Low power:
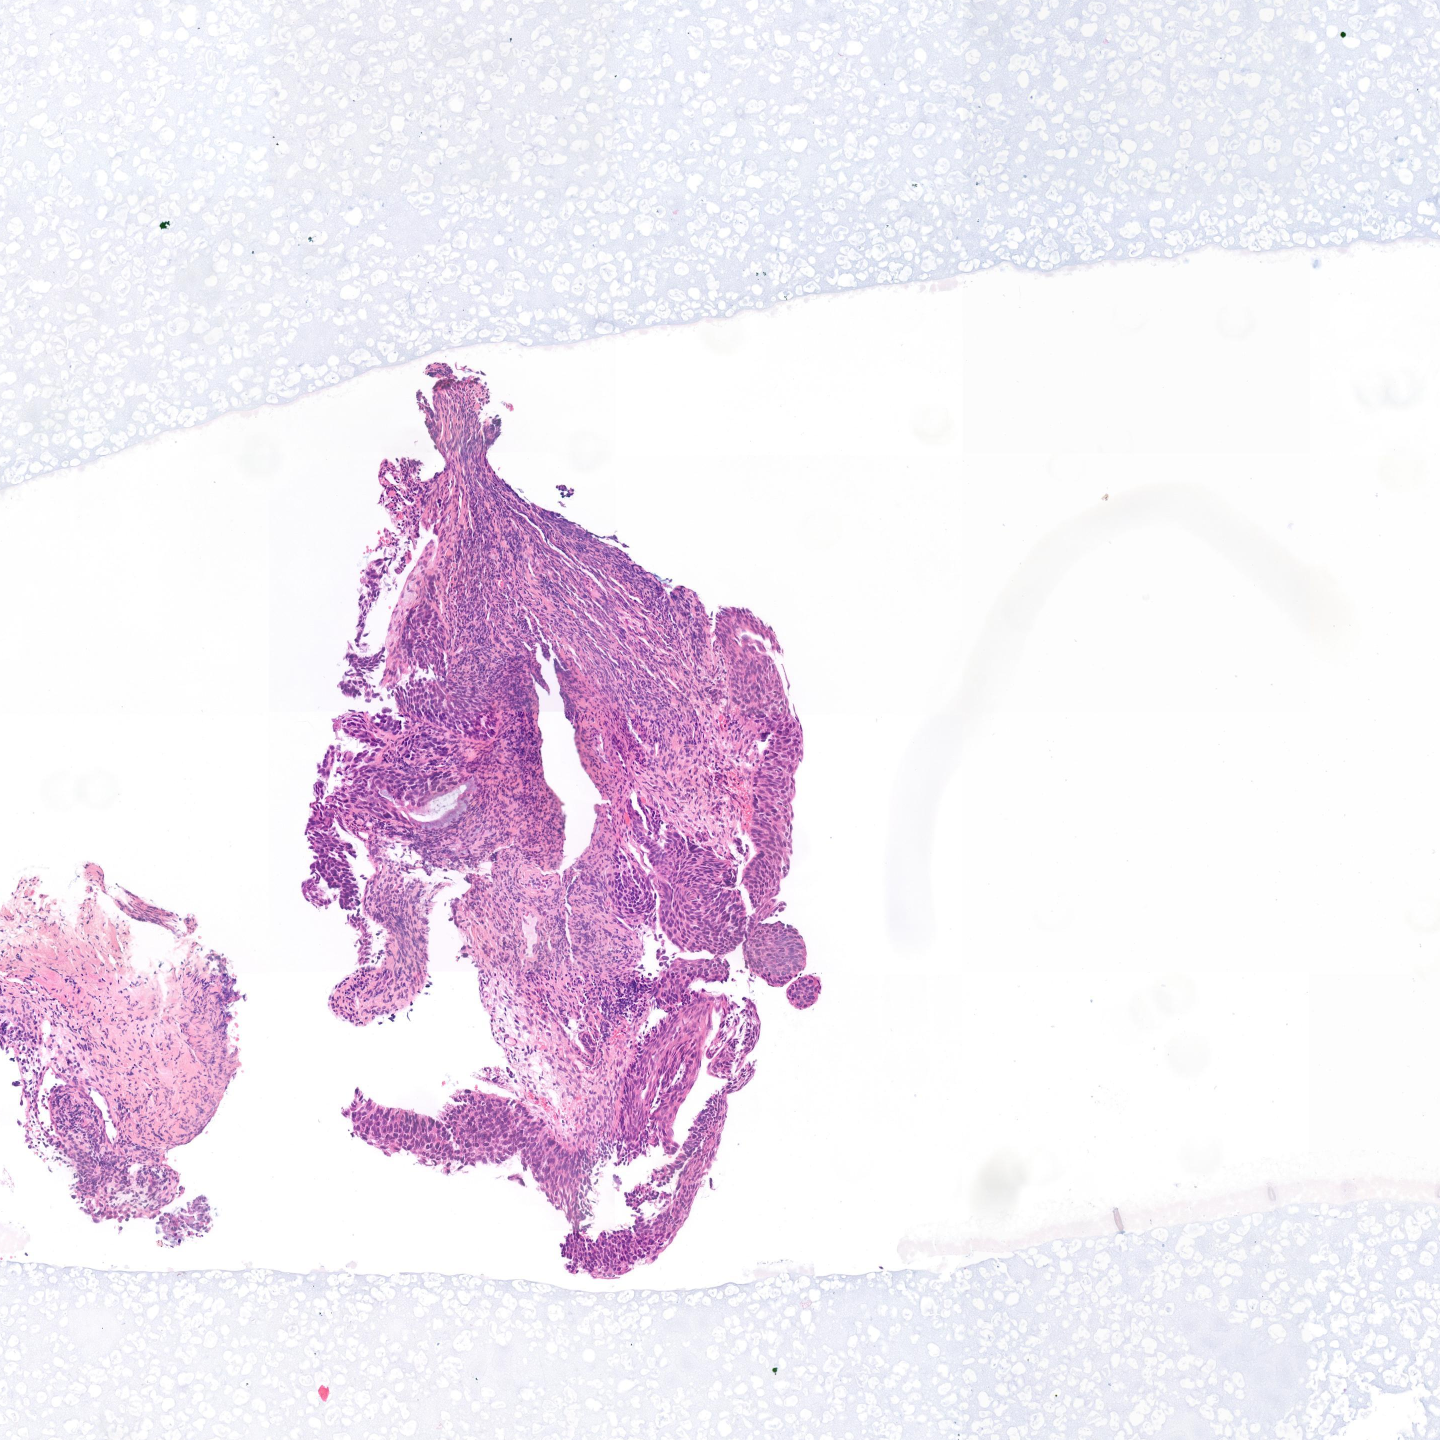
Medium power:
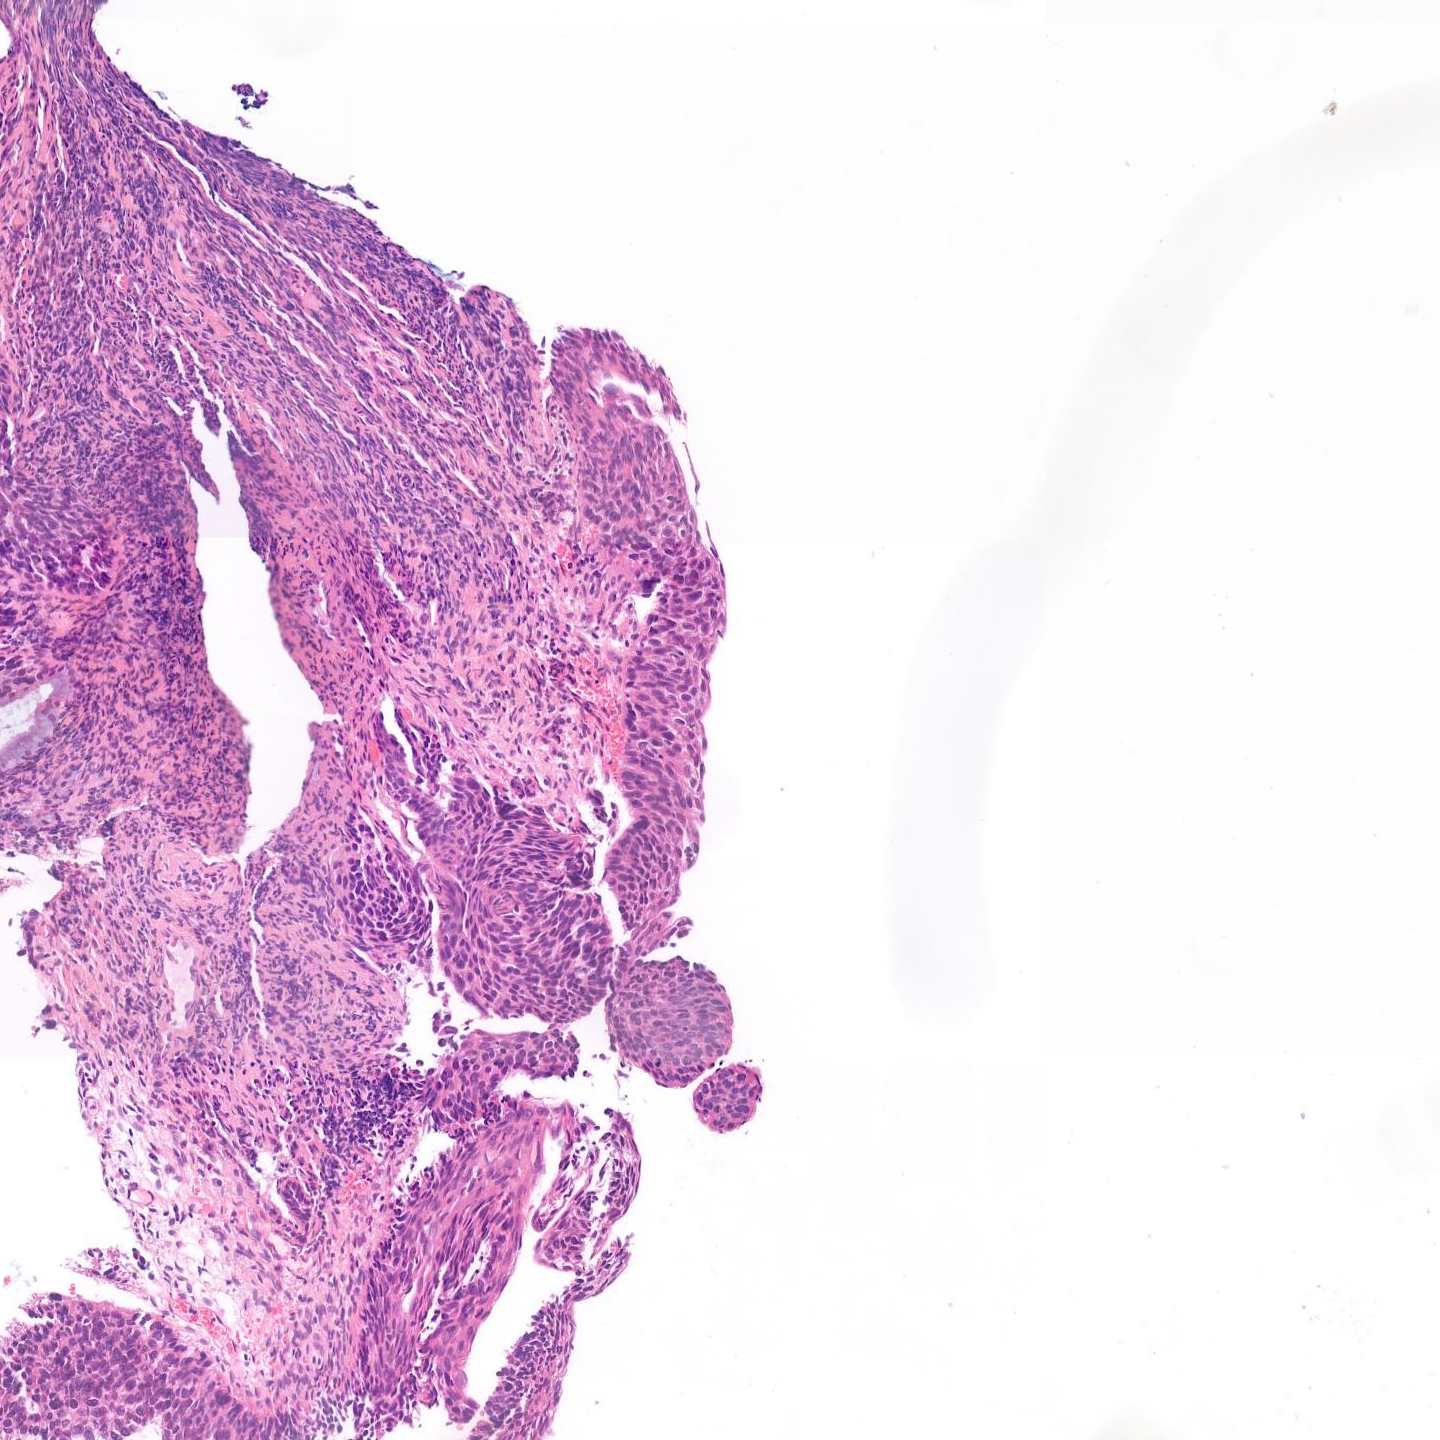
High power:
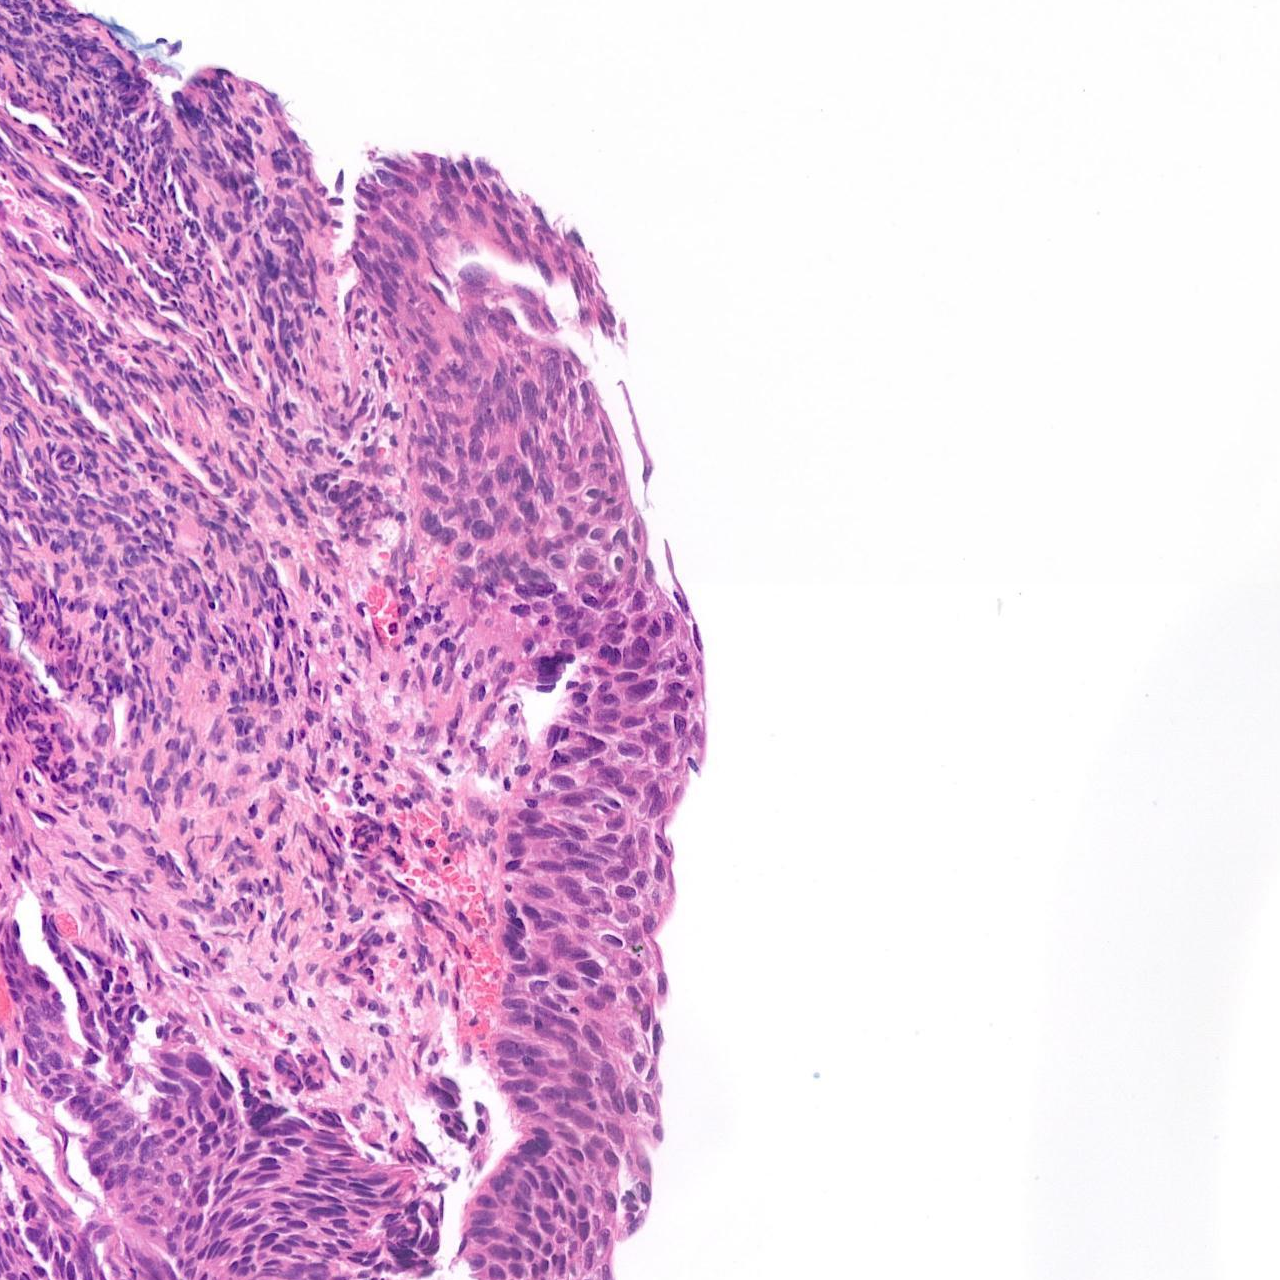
Cervical biopsy.
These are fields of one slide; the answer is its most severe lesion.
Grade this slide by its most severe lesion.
Most severe finding on the slide: high-grade squamous intraepithelial lesion.